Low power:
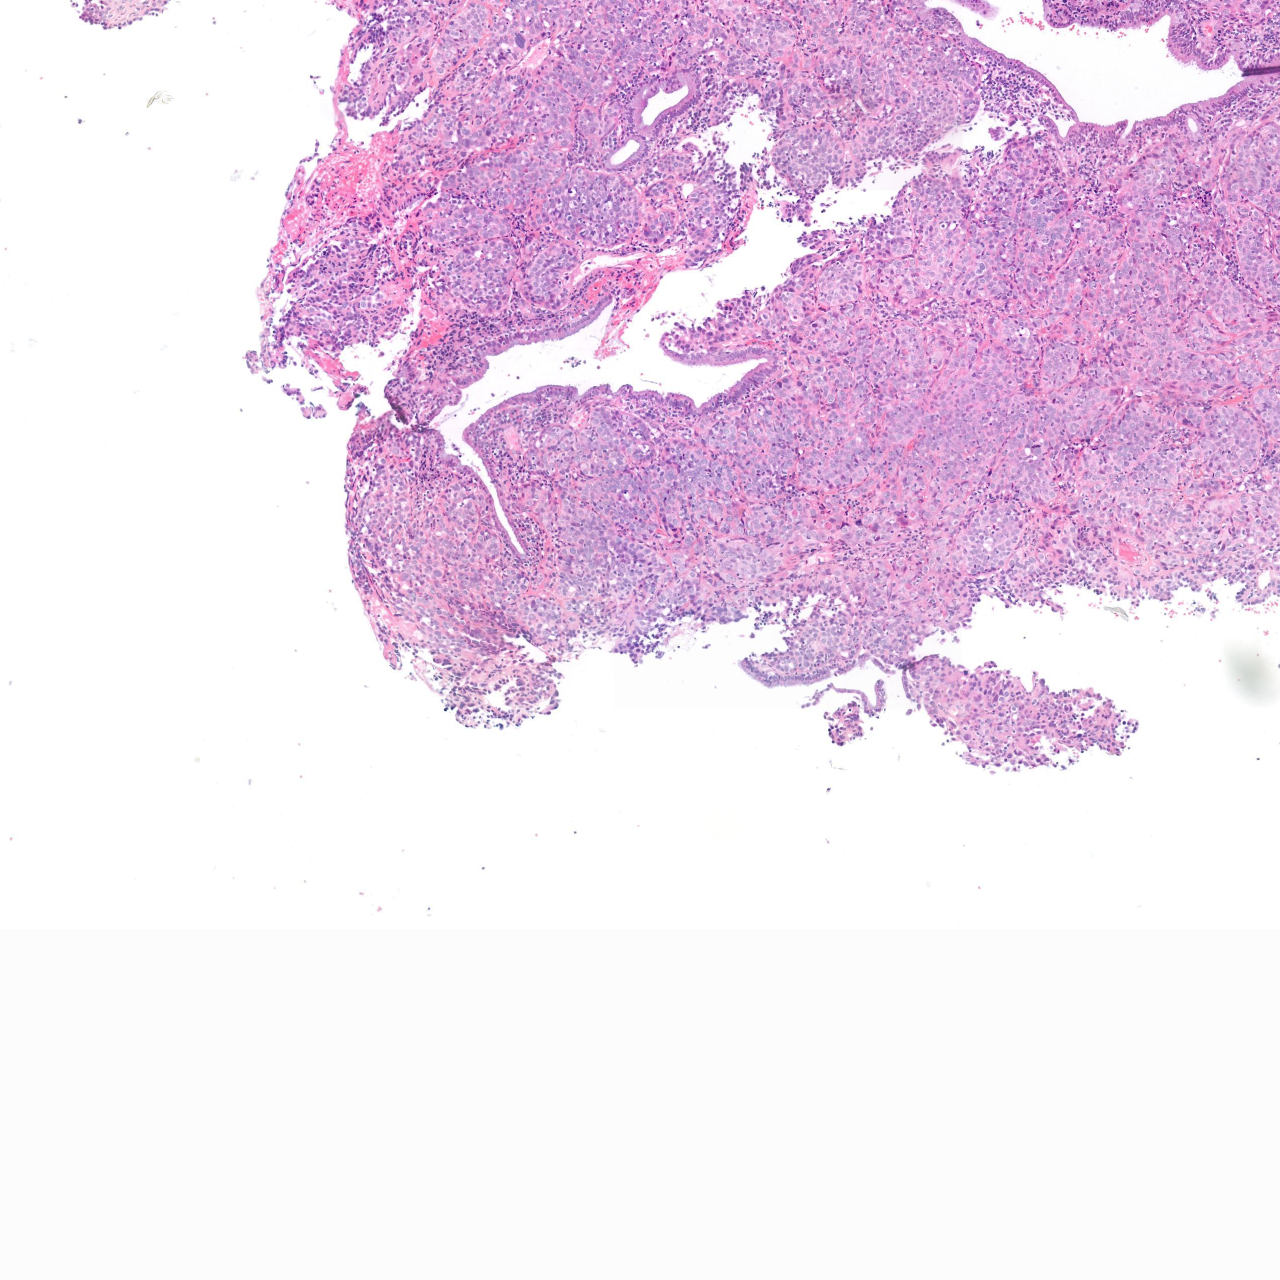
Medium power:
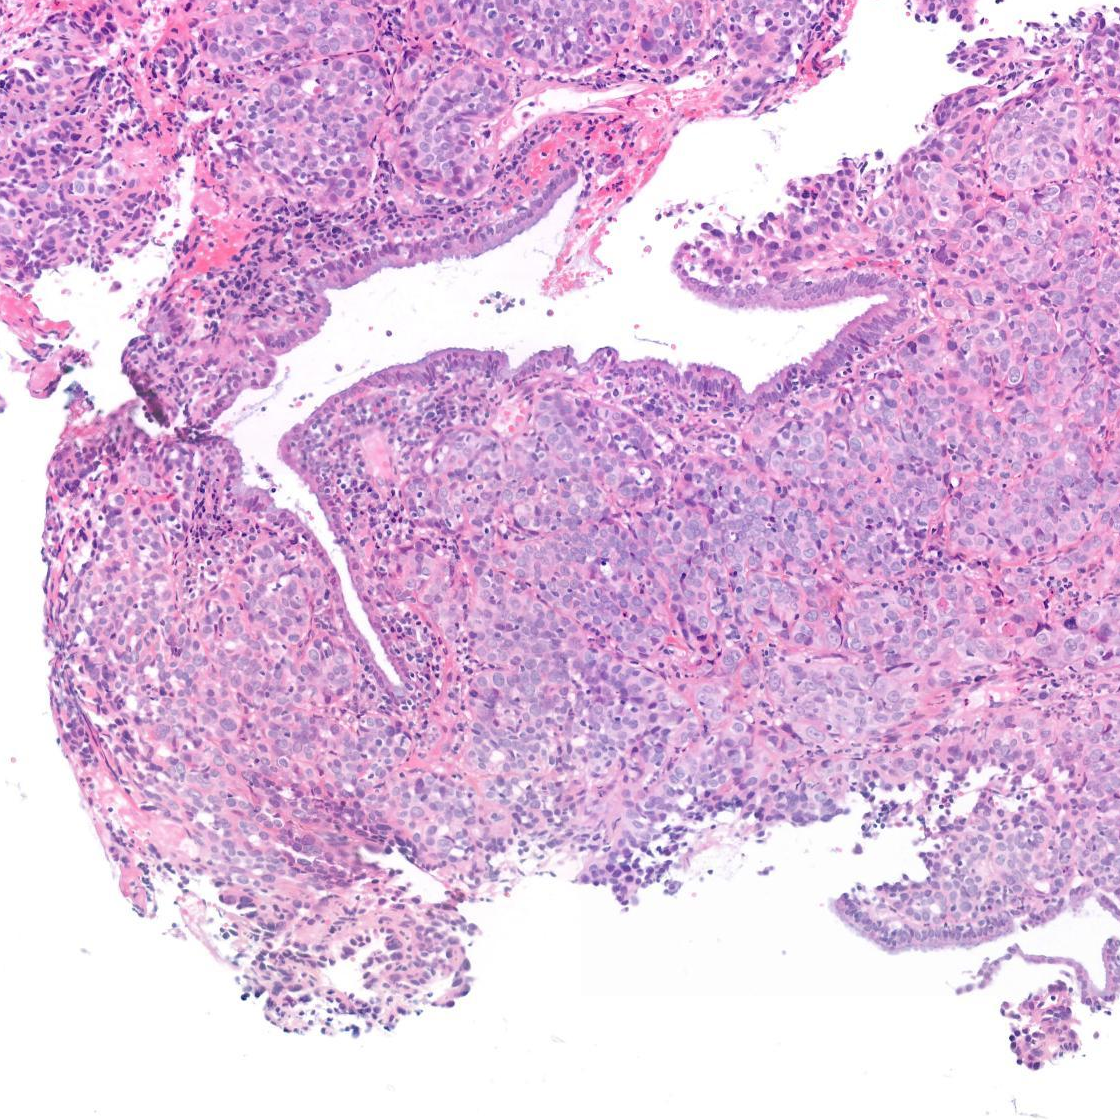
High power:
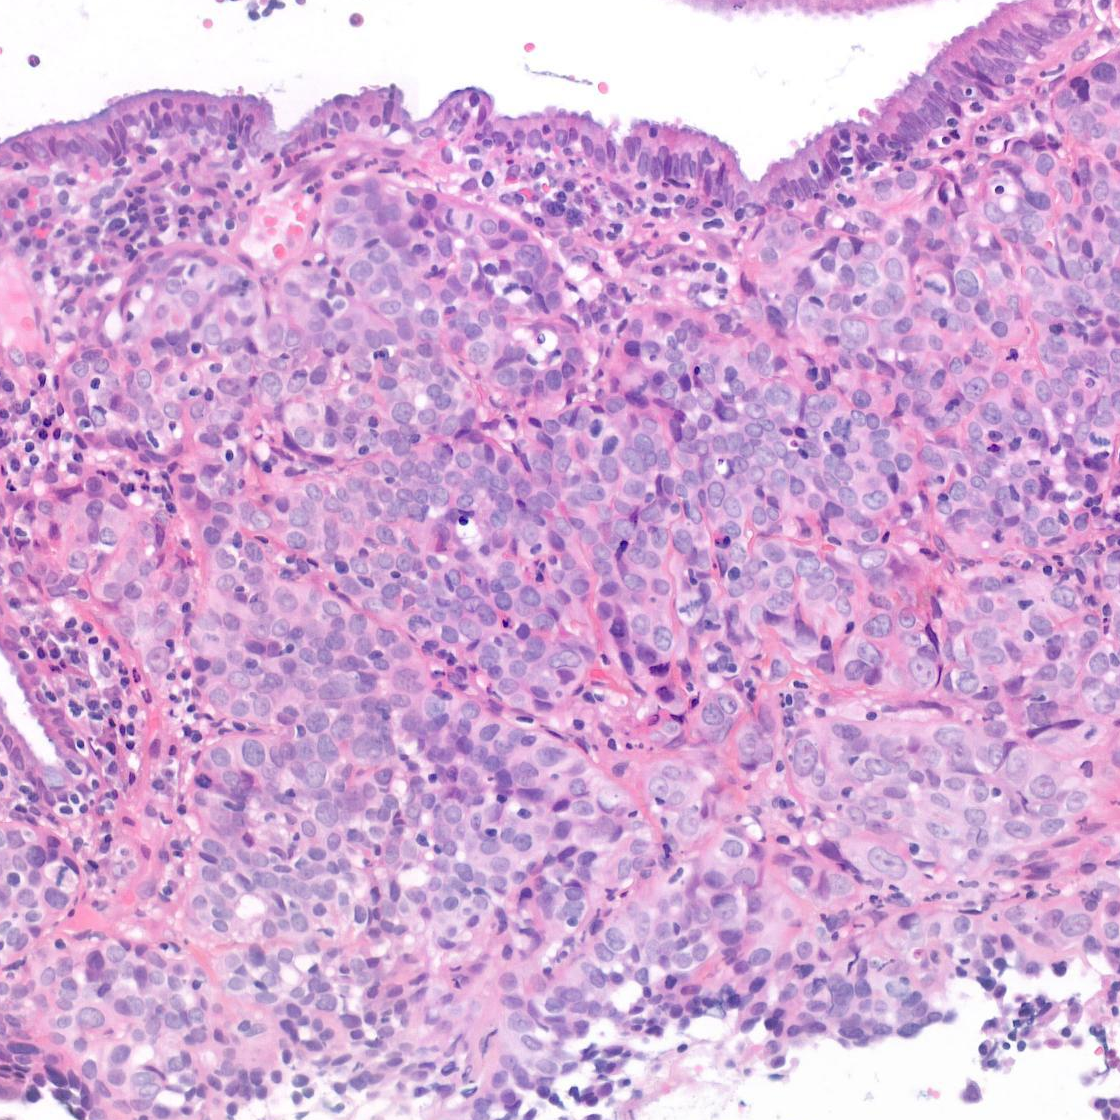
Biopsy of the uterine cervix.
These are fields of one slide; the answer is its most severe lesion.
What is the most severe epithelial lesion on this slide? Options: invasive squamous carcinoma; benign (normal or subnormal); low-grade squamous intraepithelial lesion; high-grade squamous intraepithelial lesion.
Invasive squamous carcinoma.